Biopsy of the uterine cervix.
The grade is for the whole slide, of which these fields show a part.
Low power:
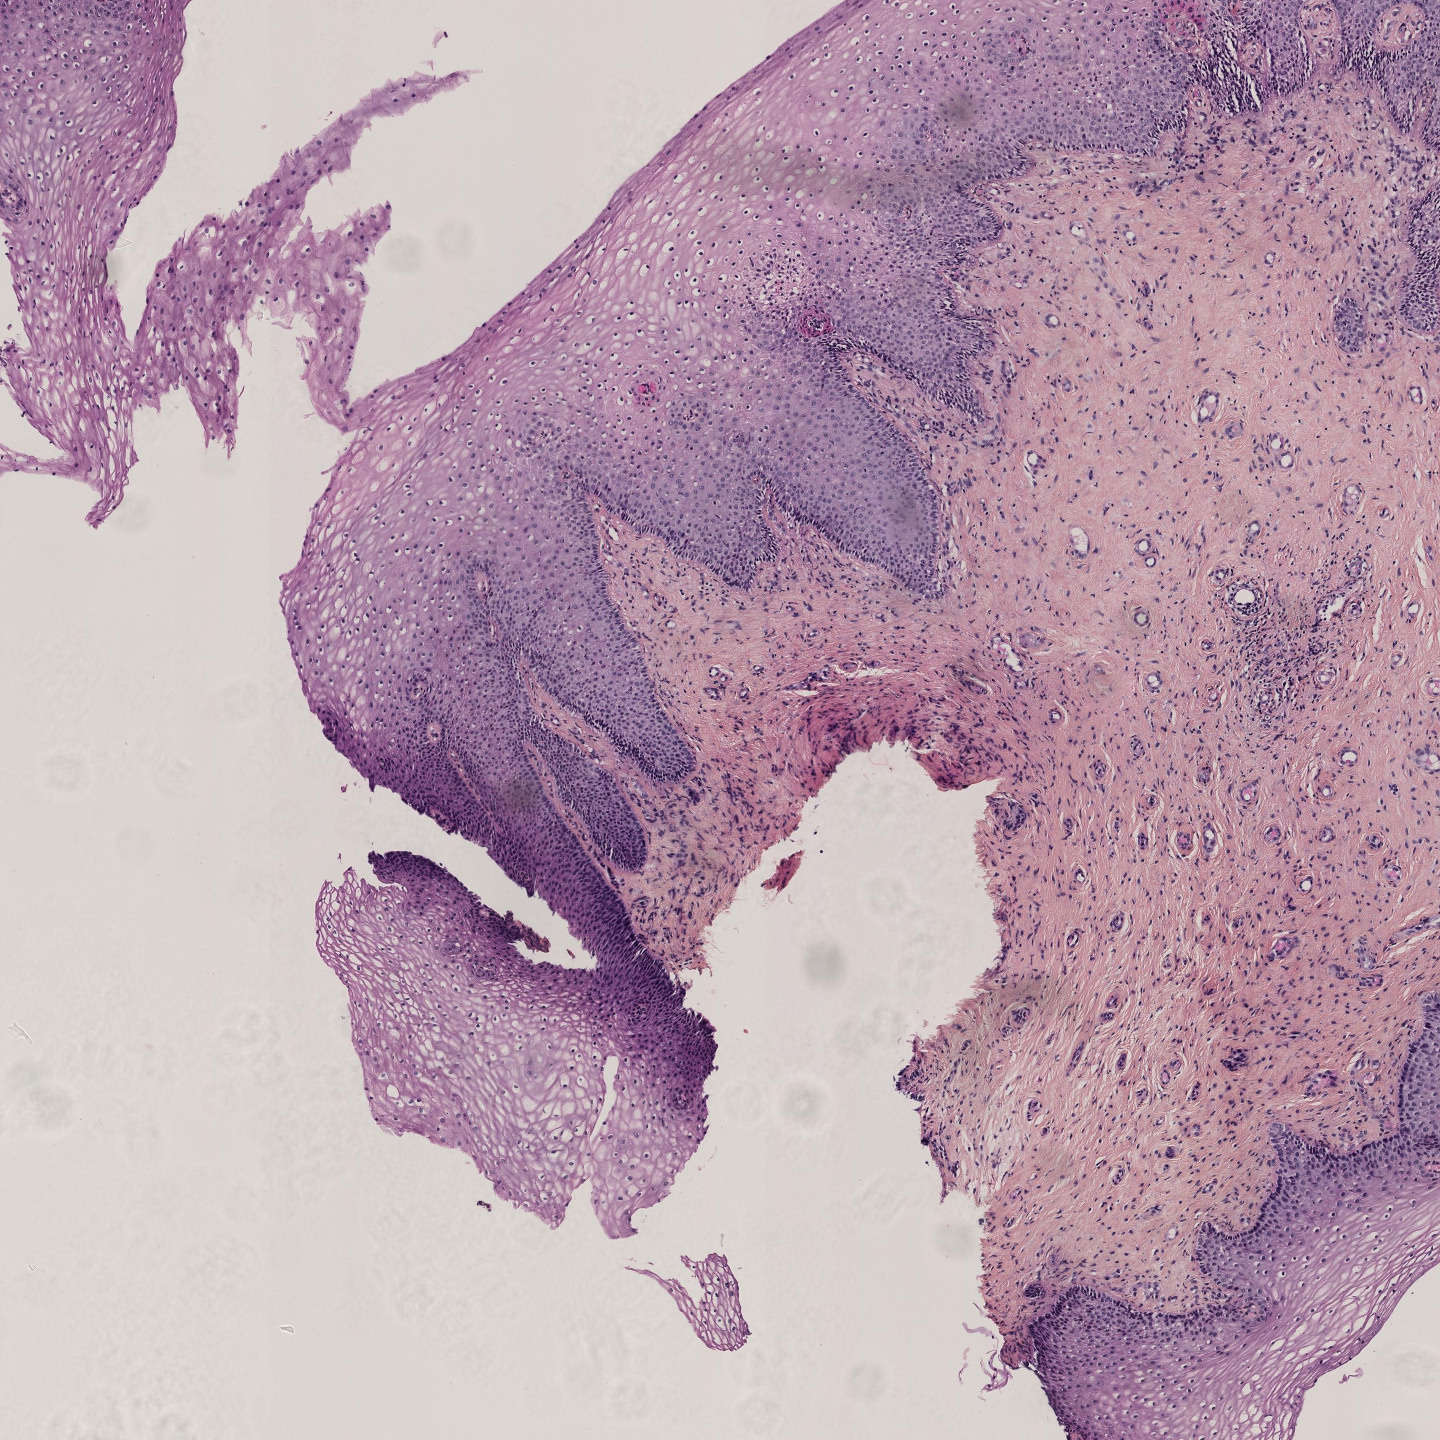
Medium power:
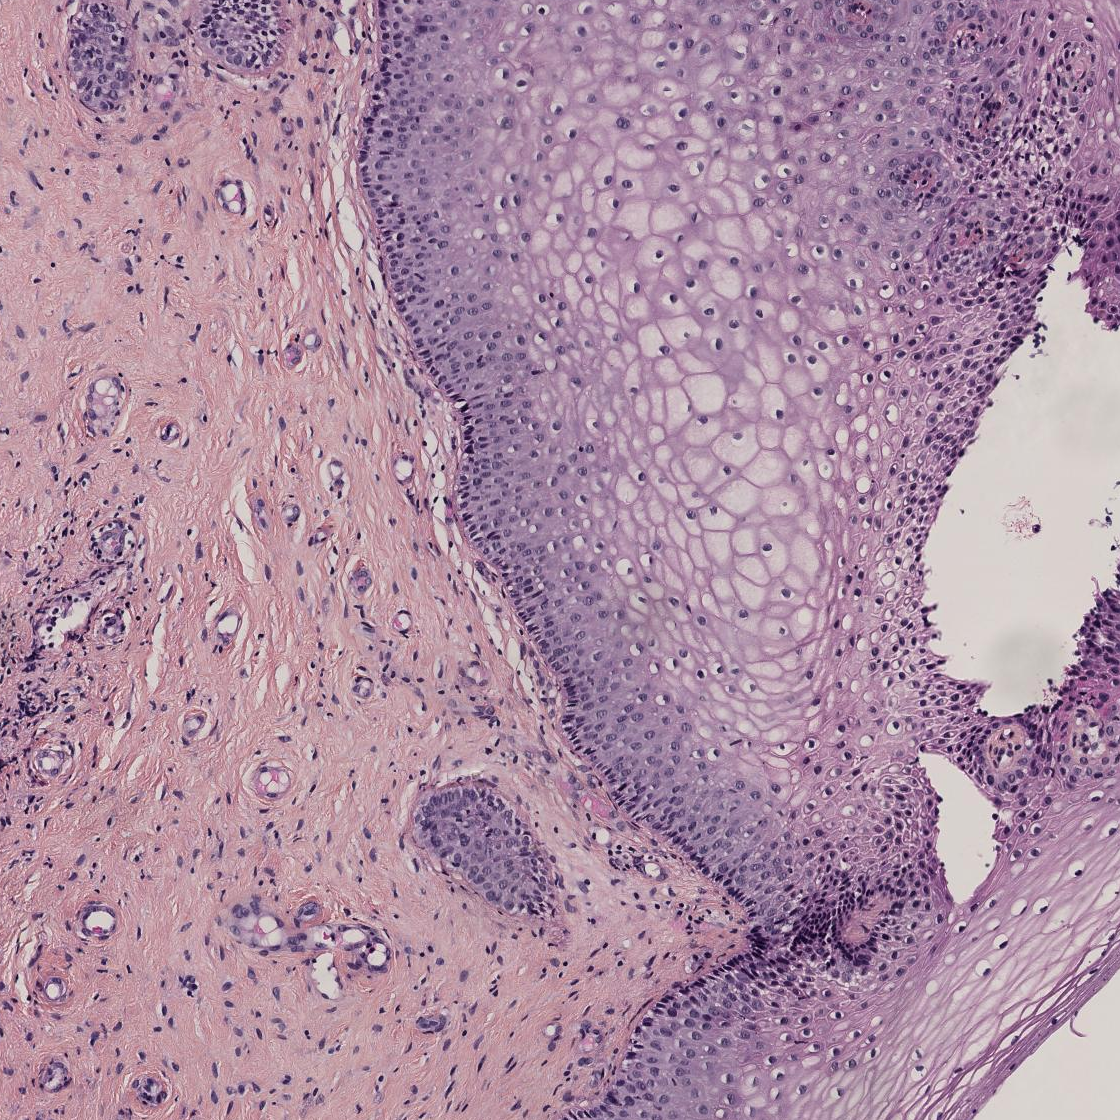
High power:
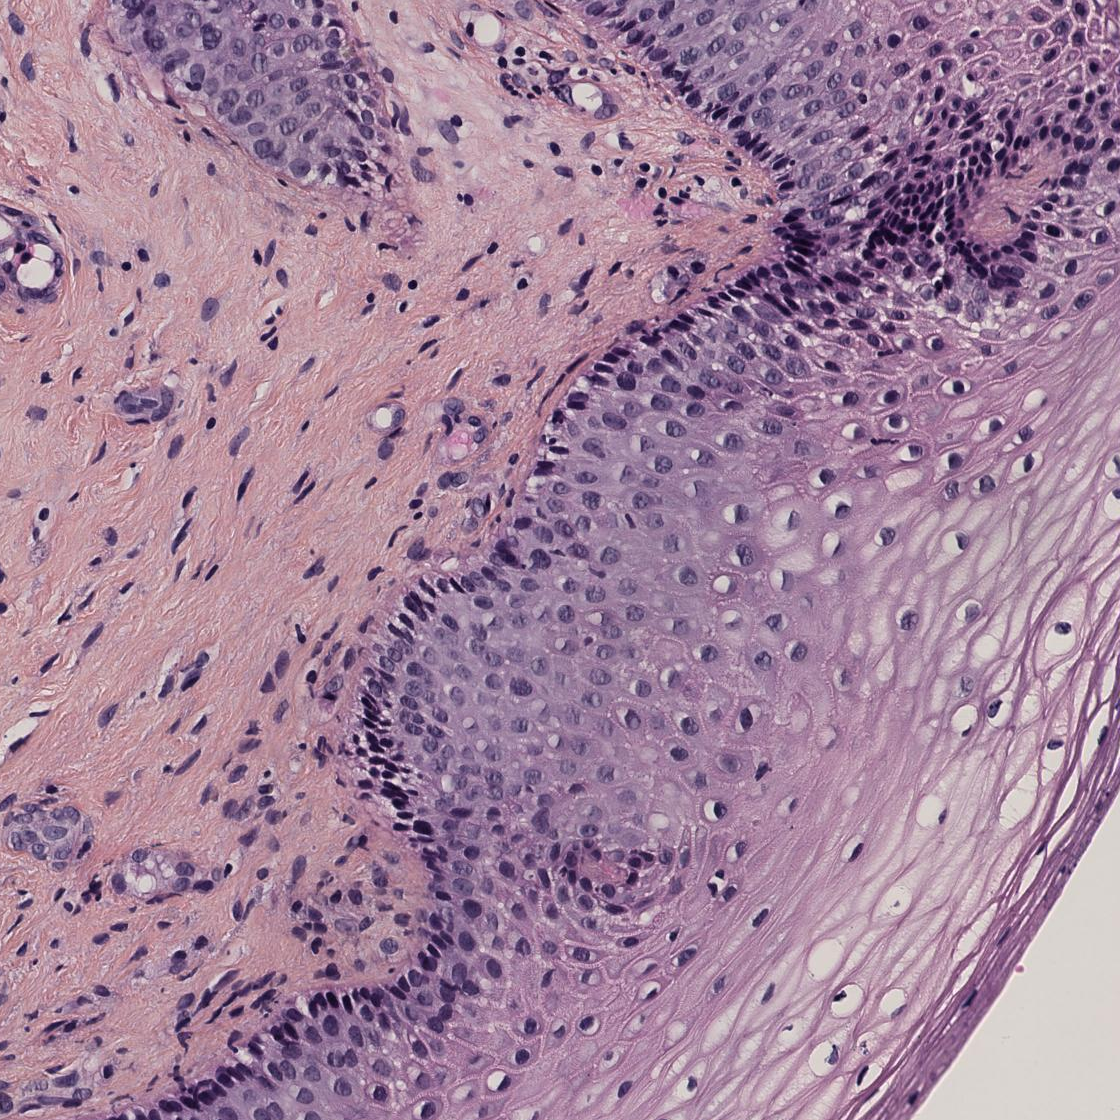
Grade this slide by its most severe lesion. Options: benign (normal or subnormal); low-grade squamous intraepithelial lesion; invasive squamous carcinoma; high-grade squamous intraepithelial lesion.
Benign (normal or subnormal).